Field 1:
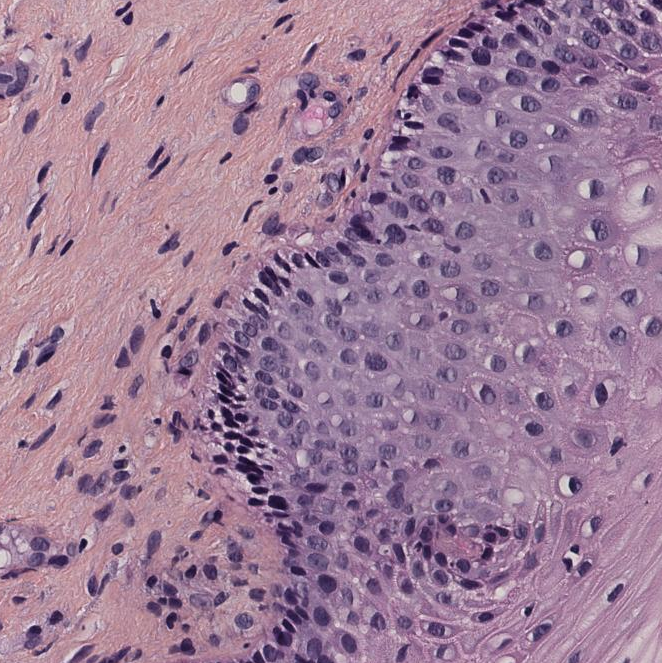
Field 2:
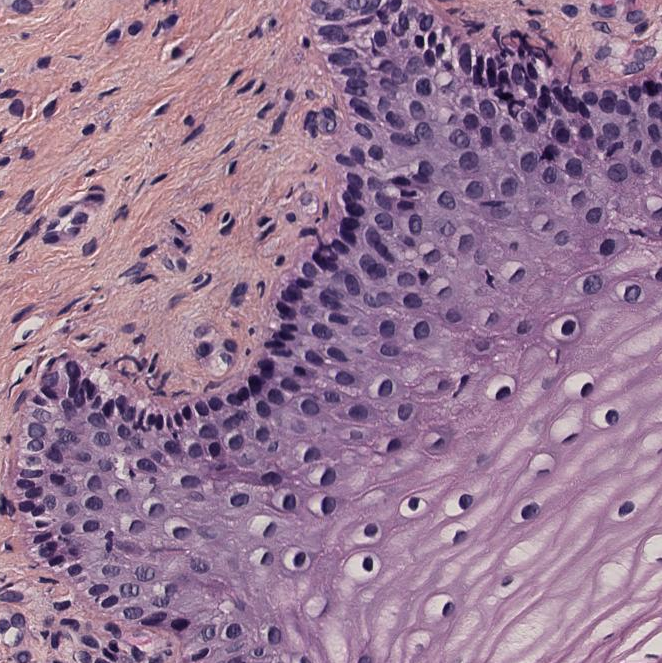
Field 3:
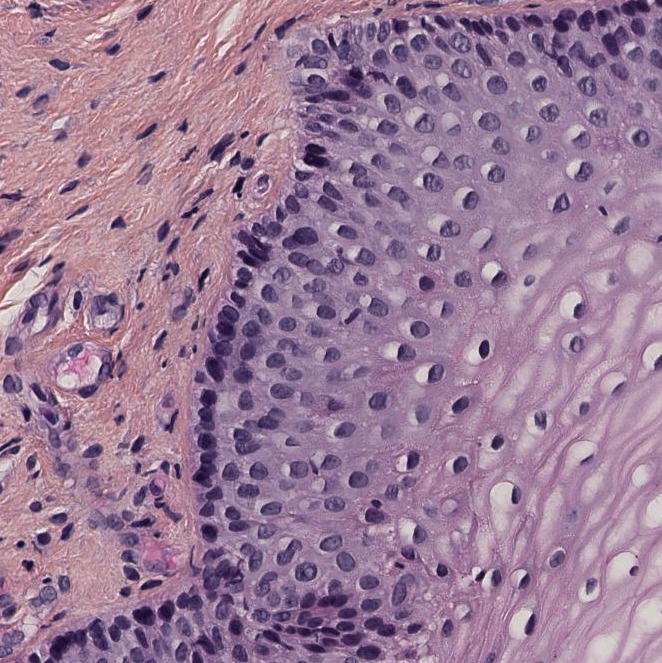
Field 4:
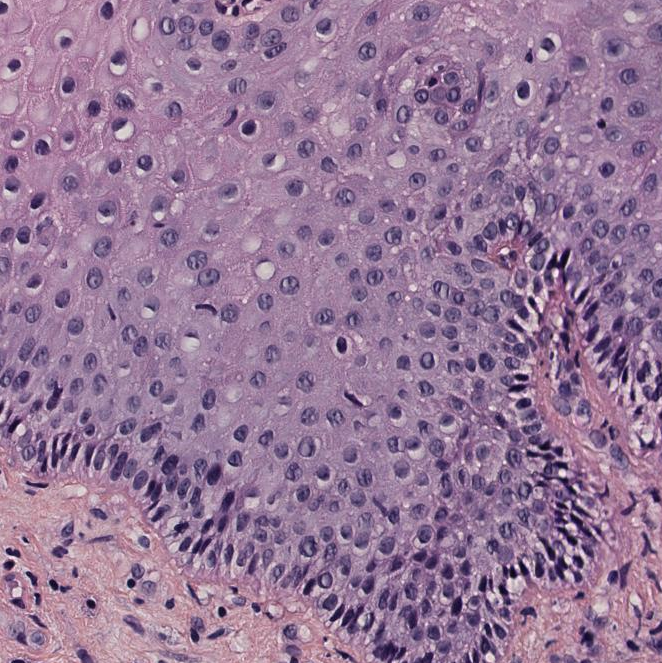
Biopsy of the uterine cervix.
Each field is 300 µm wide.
Field 1: benign.
Field 2: benign.
Field 3: benign.
Field 4: benign.